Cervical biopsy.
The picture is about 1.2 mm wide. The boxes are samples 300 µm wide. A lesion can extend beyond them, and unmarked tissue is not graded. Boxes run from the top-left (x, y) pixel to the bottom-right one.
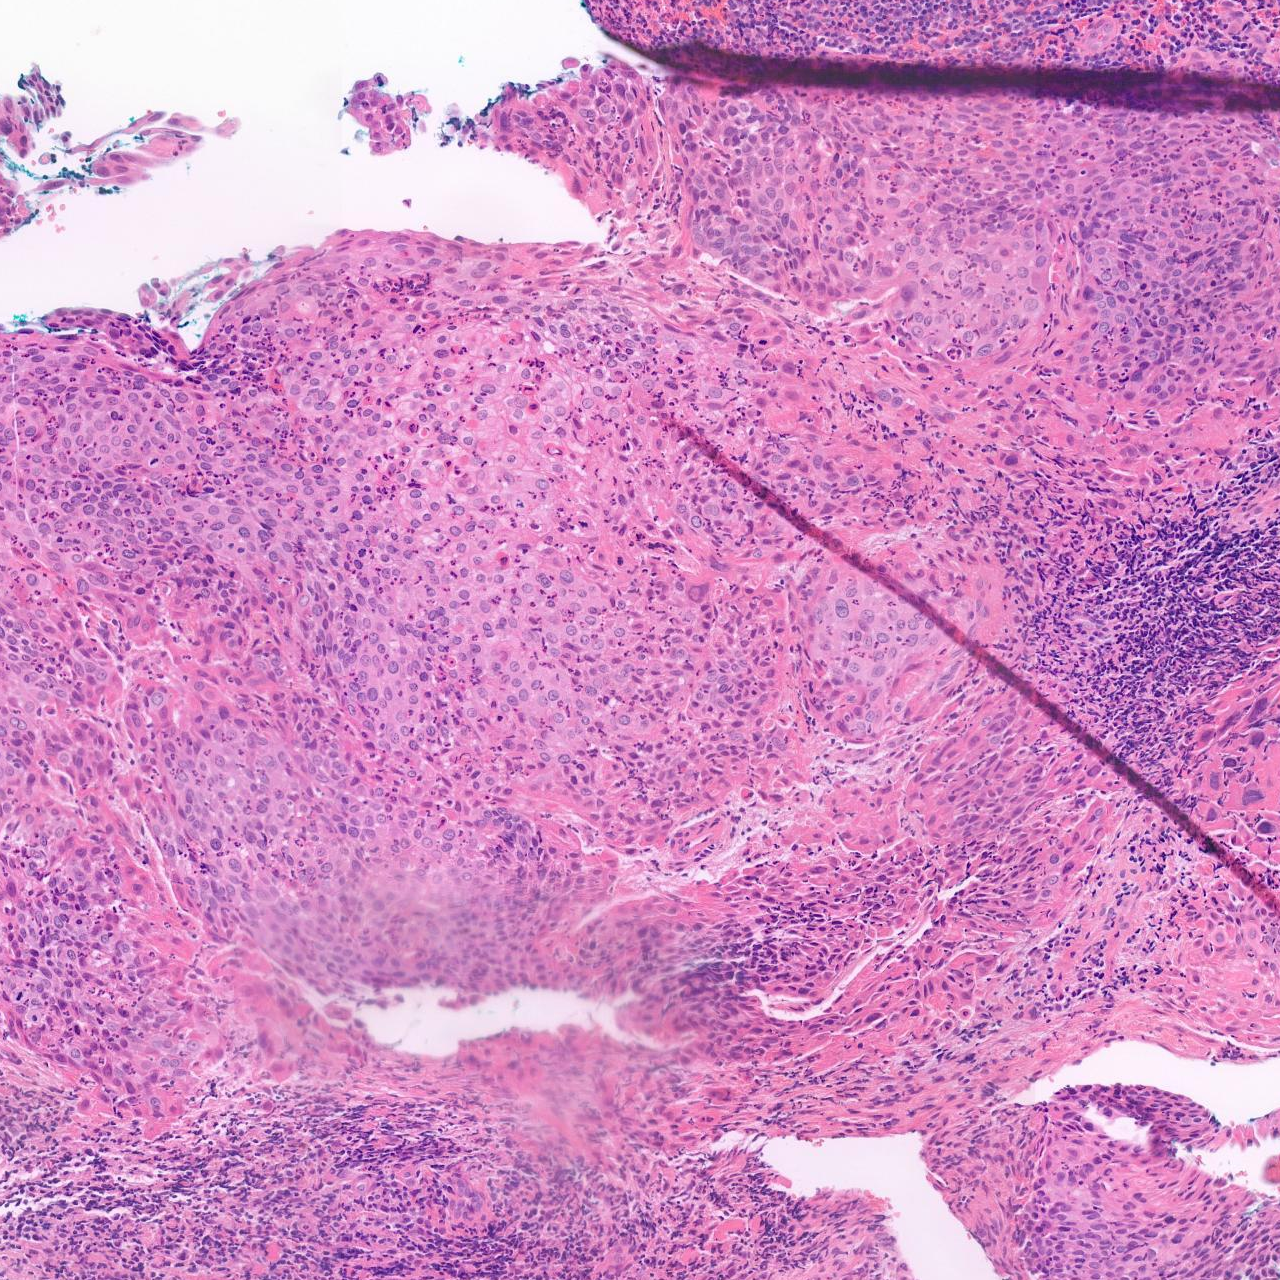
Invasive squamous carcinoma: (640, 287) to (950, 597); (52, 467) to (362, 777); (945, 700) to (1254, 1009)